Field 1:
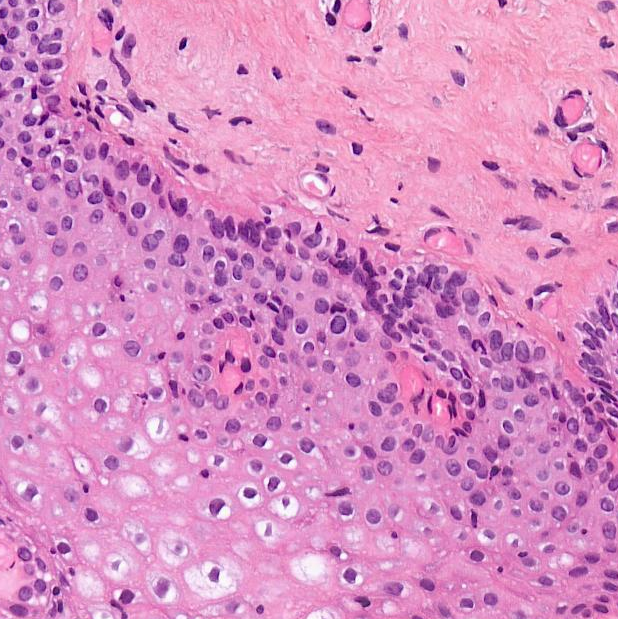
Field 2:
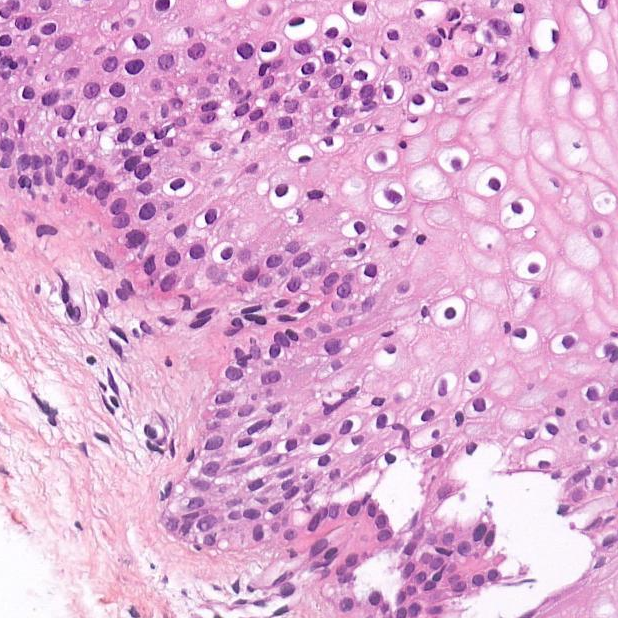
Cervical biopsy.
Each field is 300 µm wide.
Field 1: benign (normal or subnormal).
Field 2: benign (normal or subnormal).